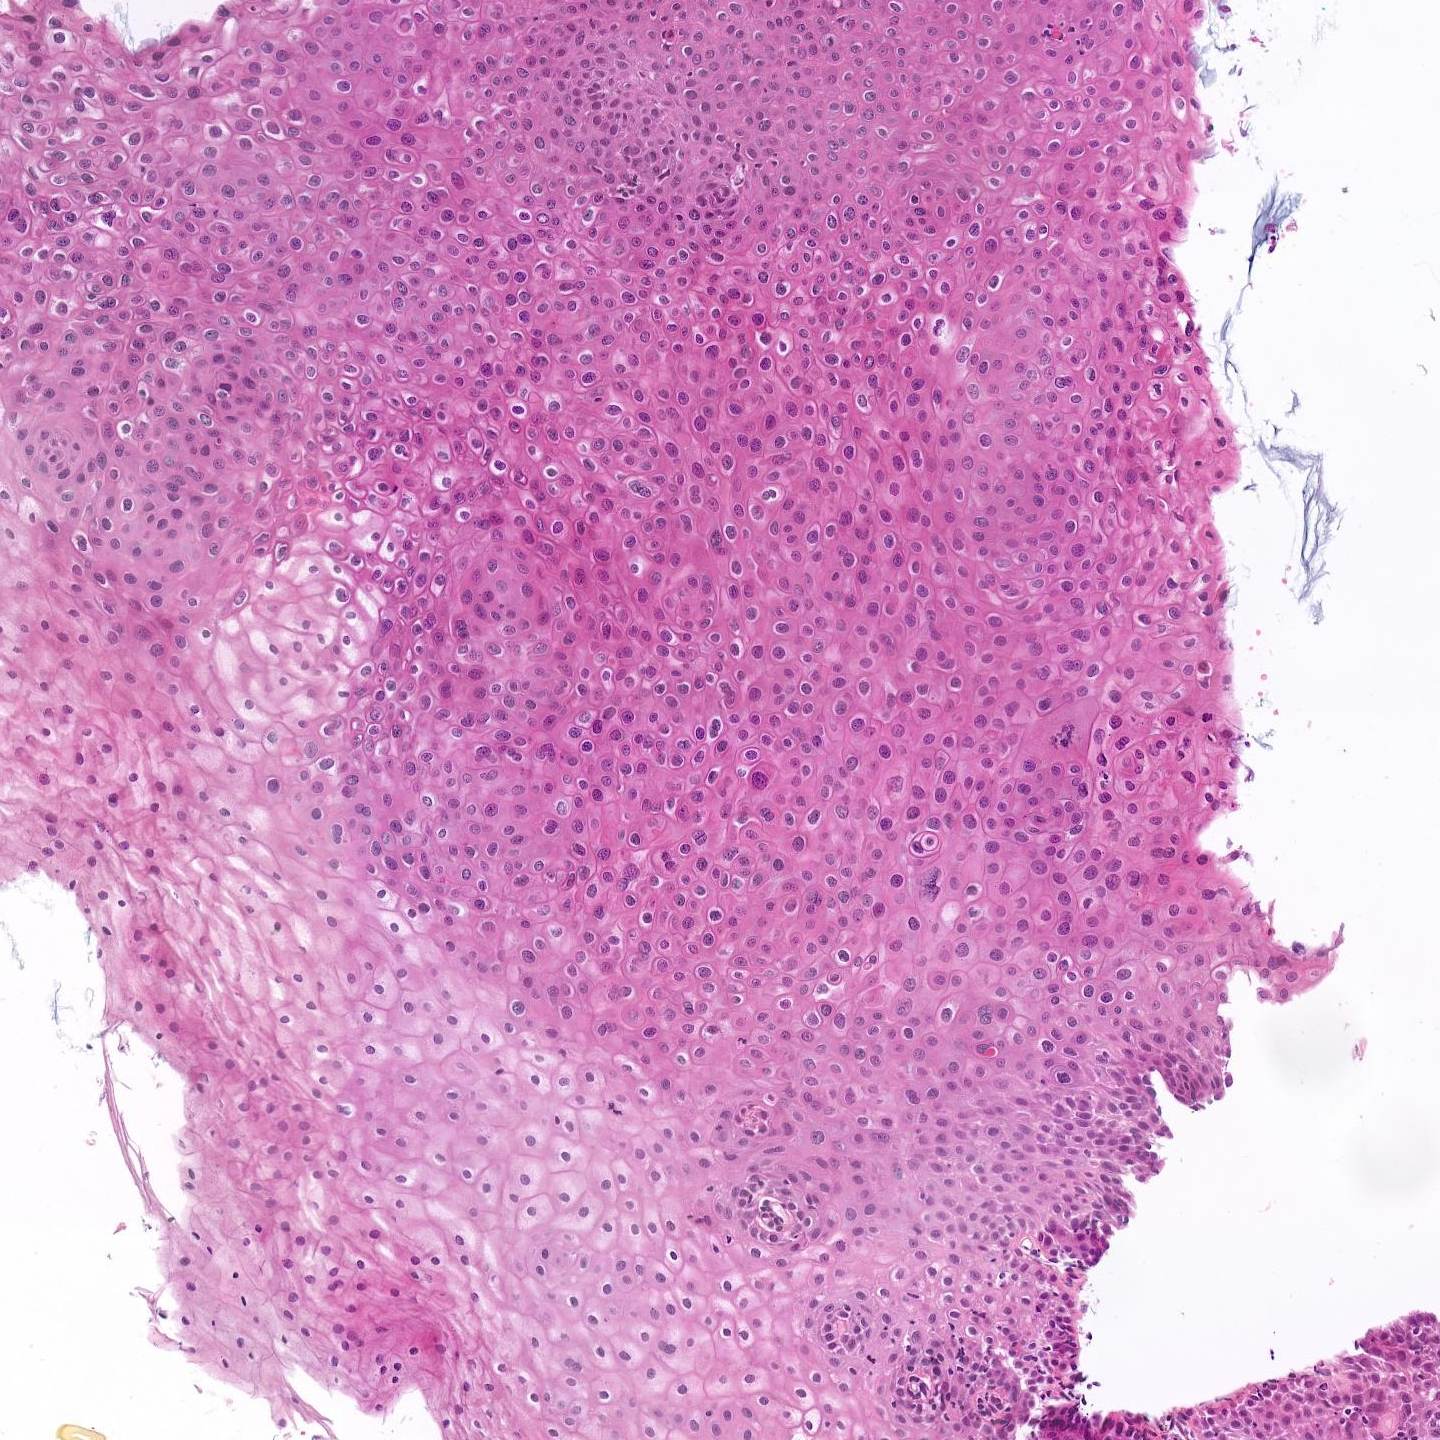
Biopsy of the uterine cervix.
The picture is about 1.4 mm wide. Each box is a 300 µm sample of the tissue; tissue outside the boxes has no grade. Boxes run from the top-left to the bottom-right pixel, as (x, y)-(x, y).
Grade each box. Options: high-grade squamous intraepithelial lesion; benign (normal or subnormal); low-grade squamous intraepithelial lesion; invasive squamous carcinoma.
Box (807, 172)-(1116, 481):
Low-grade squamous intraepithelial lesion.
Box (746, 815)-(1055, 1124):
Low-grade squamous intraepithelial lesion.
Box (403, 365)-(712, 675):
Low-grade squamous intraepithelial lesion.
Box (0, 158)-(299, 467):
Low-grade squamous intraepithelial lesion.